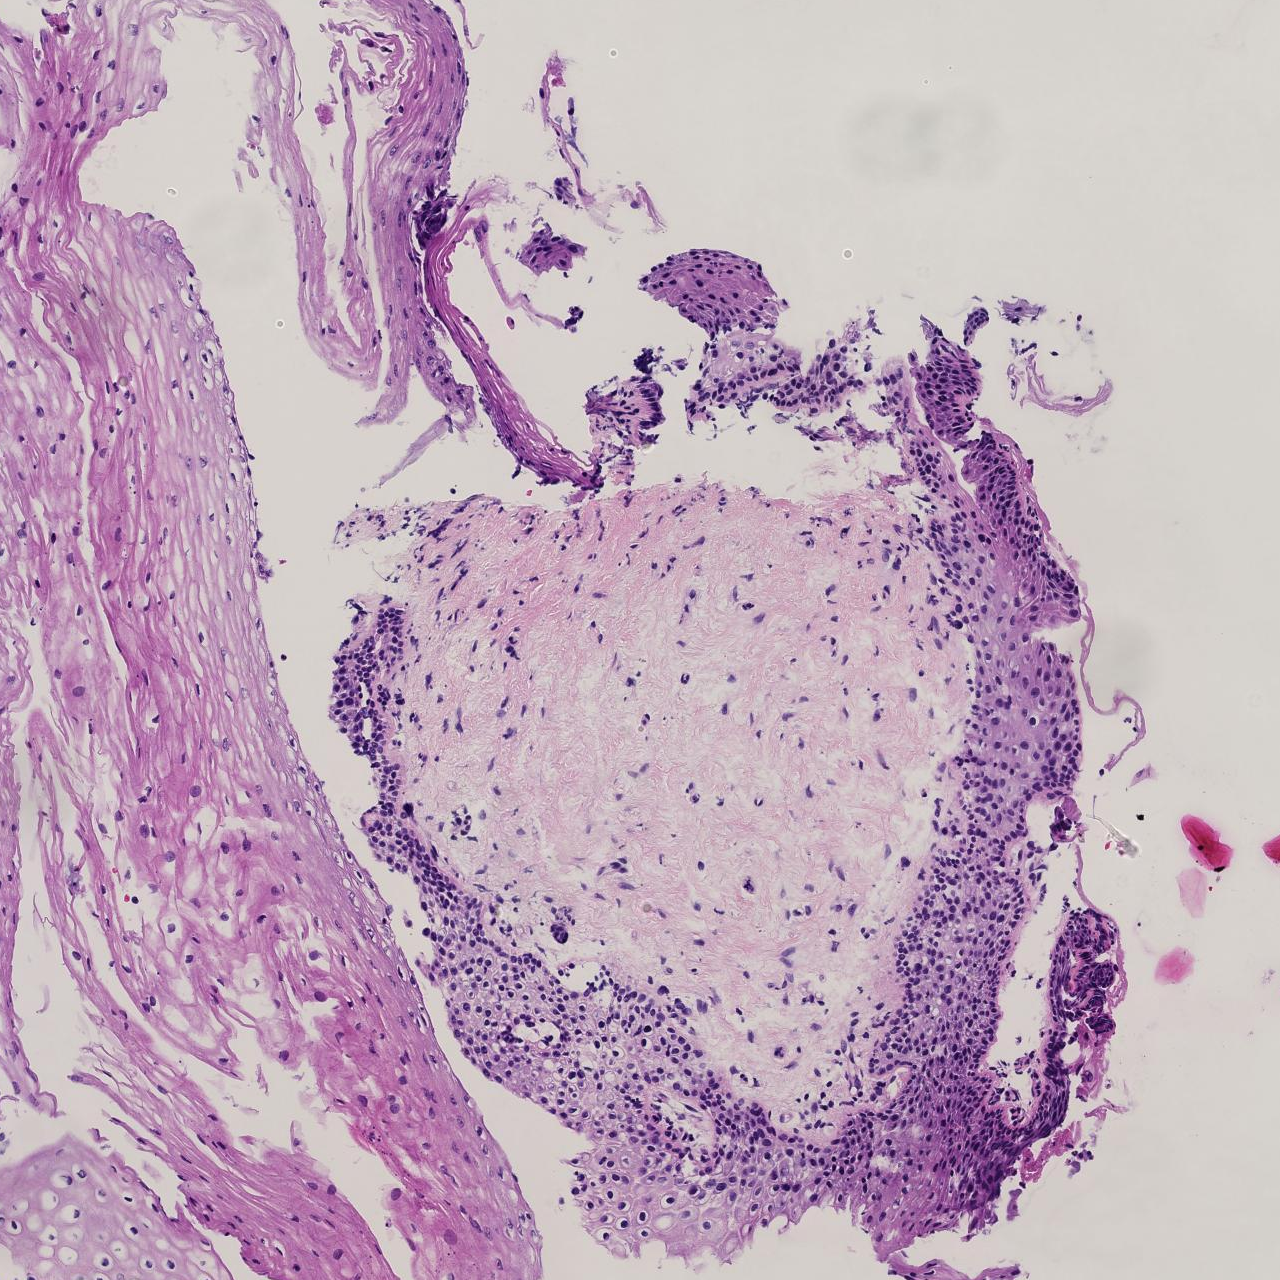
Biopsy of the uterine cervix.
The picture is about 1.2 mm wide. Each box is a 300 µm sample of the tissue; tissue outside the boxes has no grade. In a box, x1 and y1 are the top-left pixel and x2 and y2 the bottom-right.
Benign (normal or subnormal): x1=808 y1=563 x2=1139 y2=894